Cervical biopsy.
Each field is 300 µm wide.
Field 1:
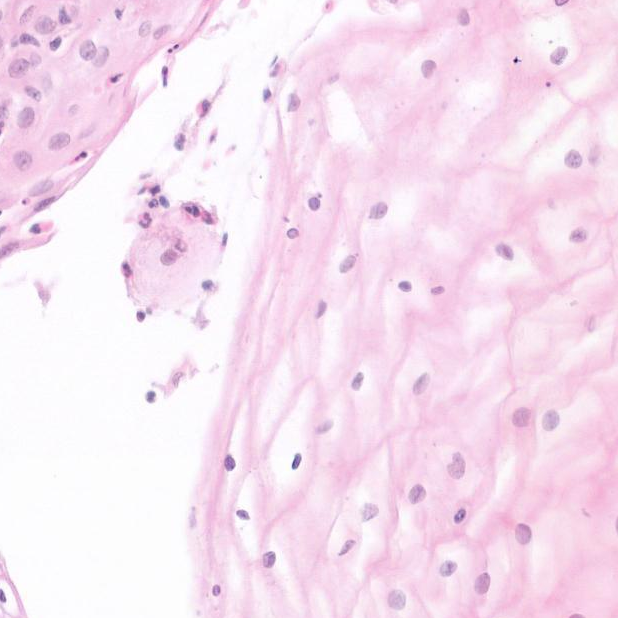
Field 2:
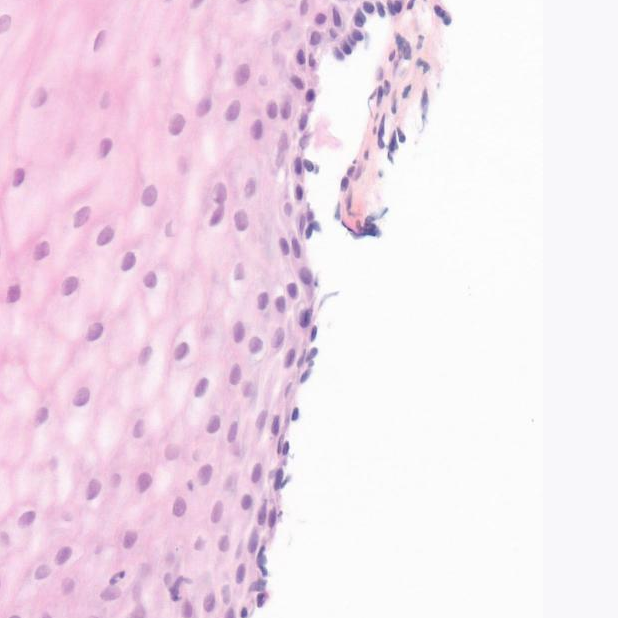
Field 1: benign.
Field 2: benign.